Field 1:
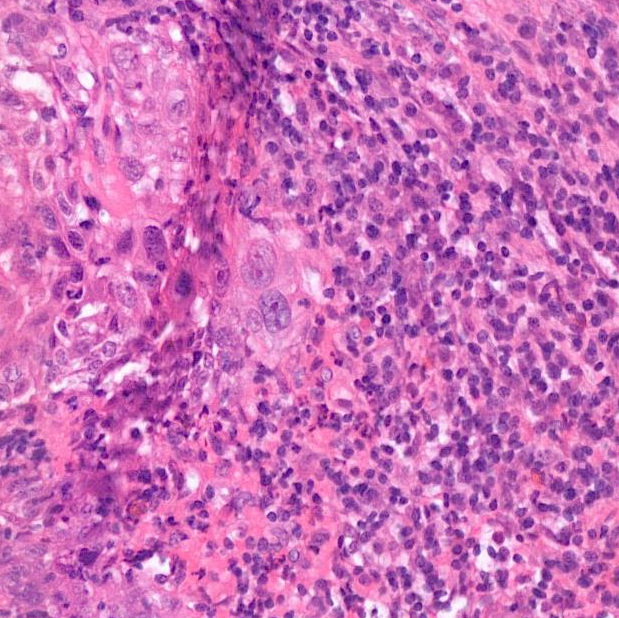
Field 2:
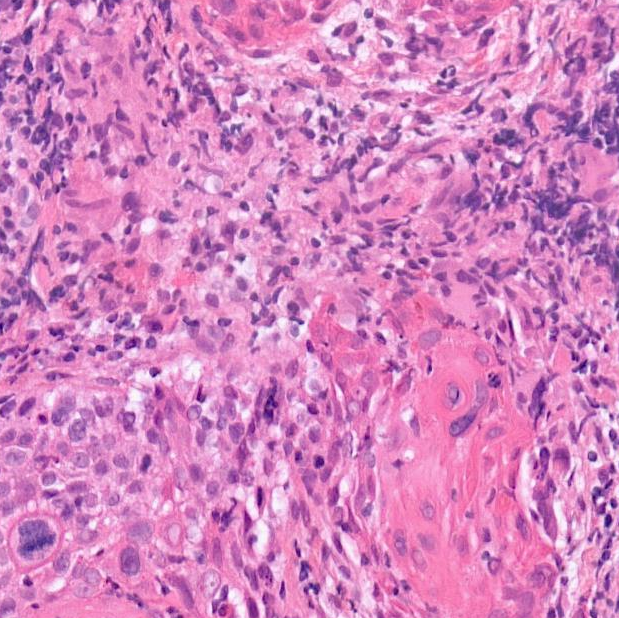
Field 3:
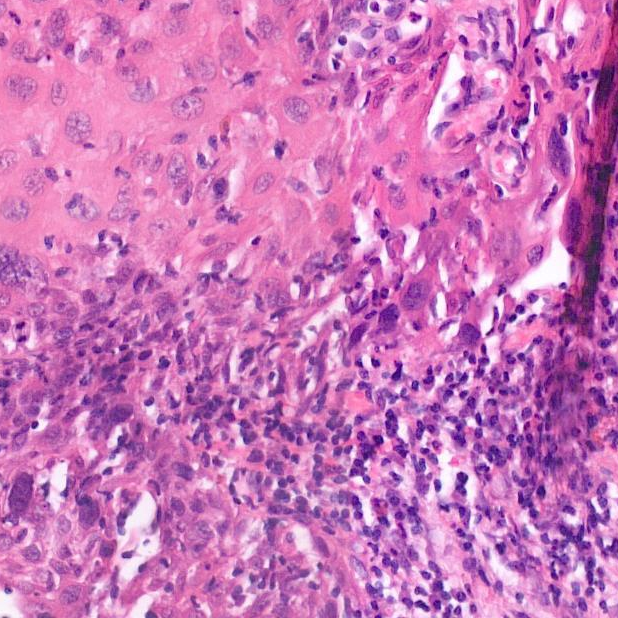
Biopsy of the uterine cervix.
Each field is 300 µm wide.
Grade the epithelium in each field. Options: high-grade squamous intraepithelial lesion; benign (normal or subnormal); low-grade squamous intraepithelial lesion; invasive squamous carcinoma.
Field 1: invasive squamous carcinoma.
Field 2: invasive squamous carcinoma.
Field 3: invasive squamous carcinoma.